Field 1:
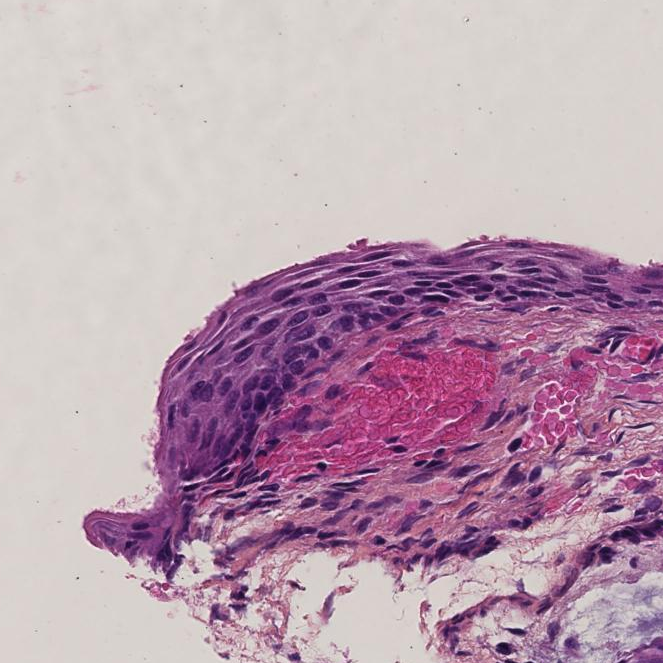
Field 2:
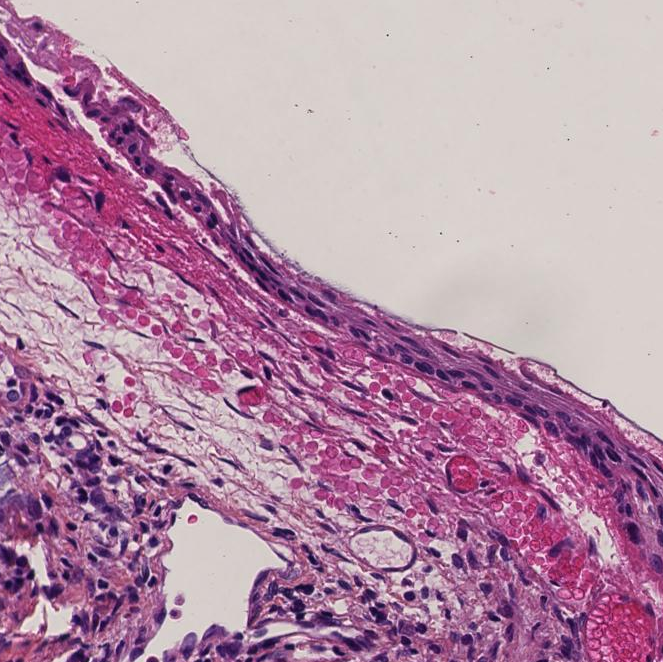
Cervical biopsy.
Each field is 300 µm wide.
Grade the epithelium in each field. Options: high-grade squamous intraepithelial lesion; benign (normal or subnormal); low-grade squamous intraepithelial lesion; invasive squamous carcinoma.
Field 1: benign (normal or subnormal).
Field 2: benign (normal or subnormal).